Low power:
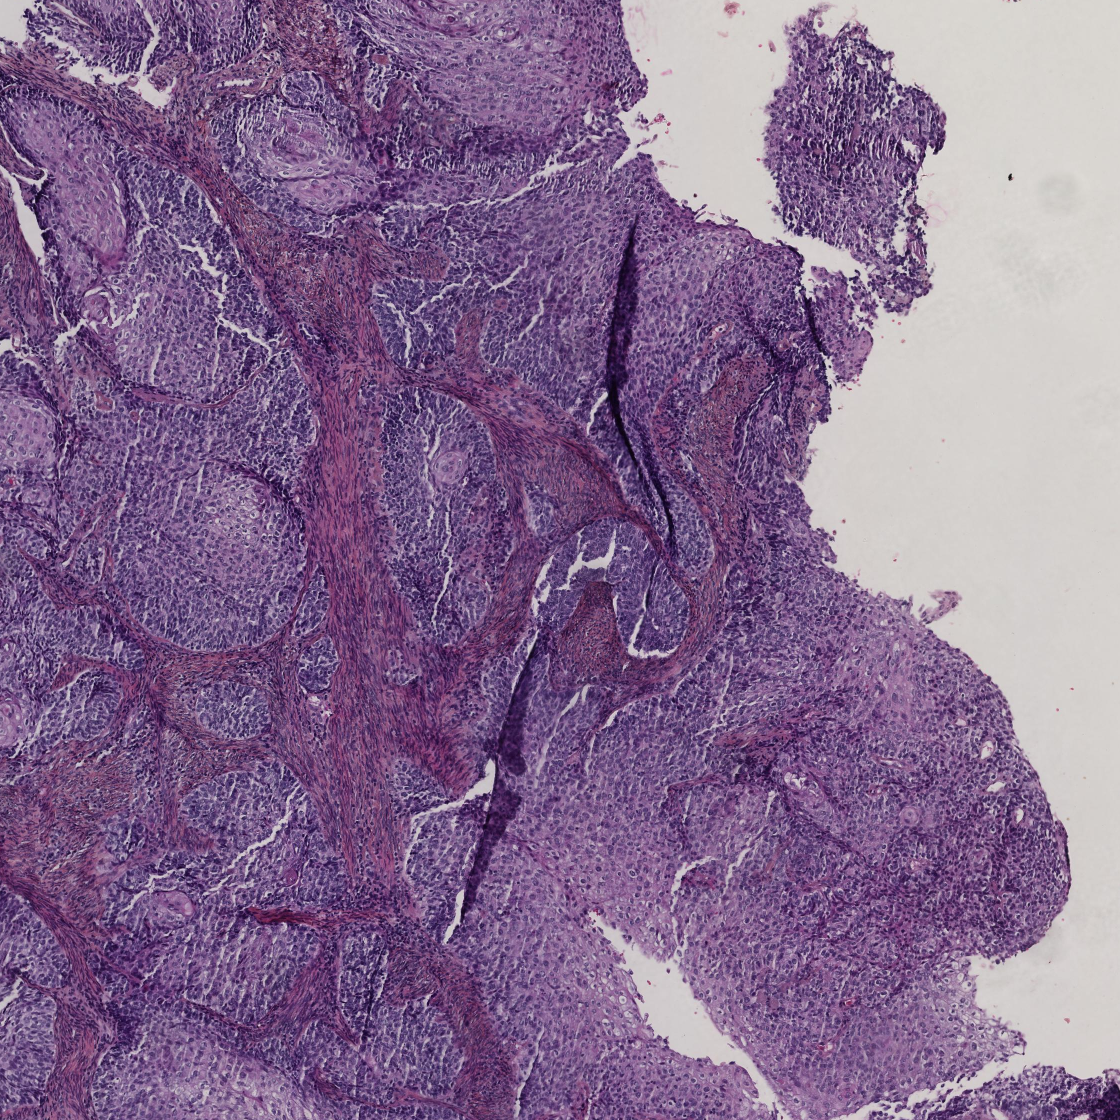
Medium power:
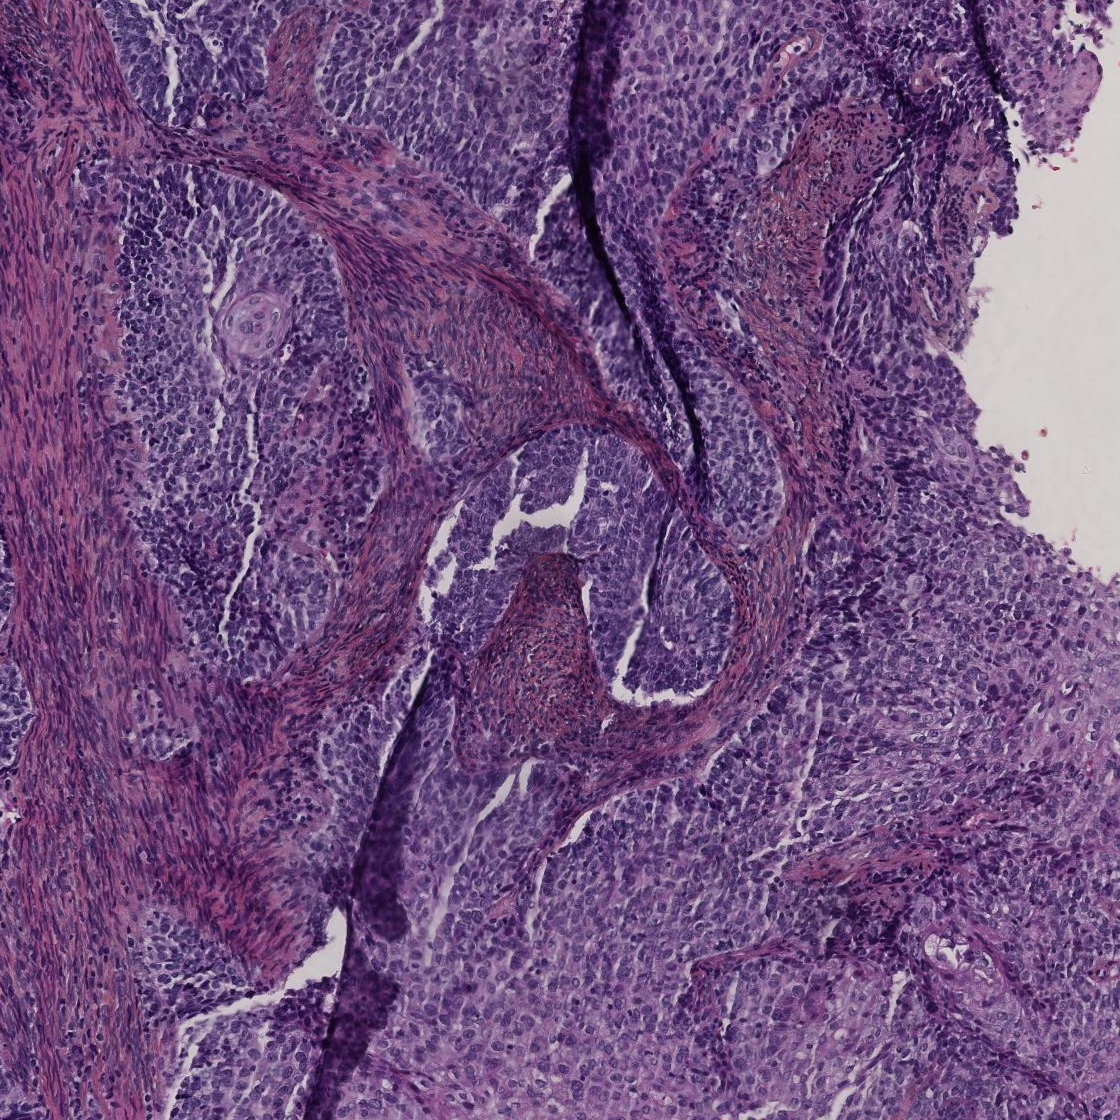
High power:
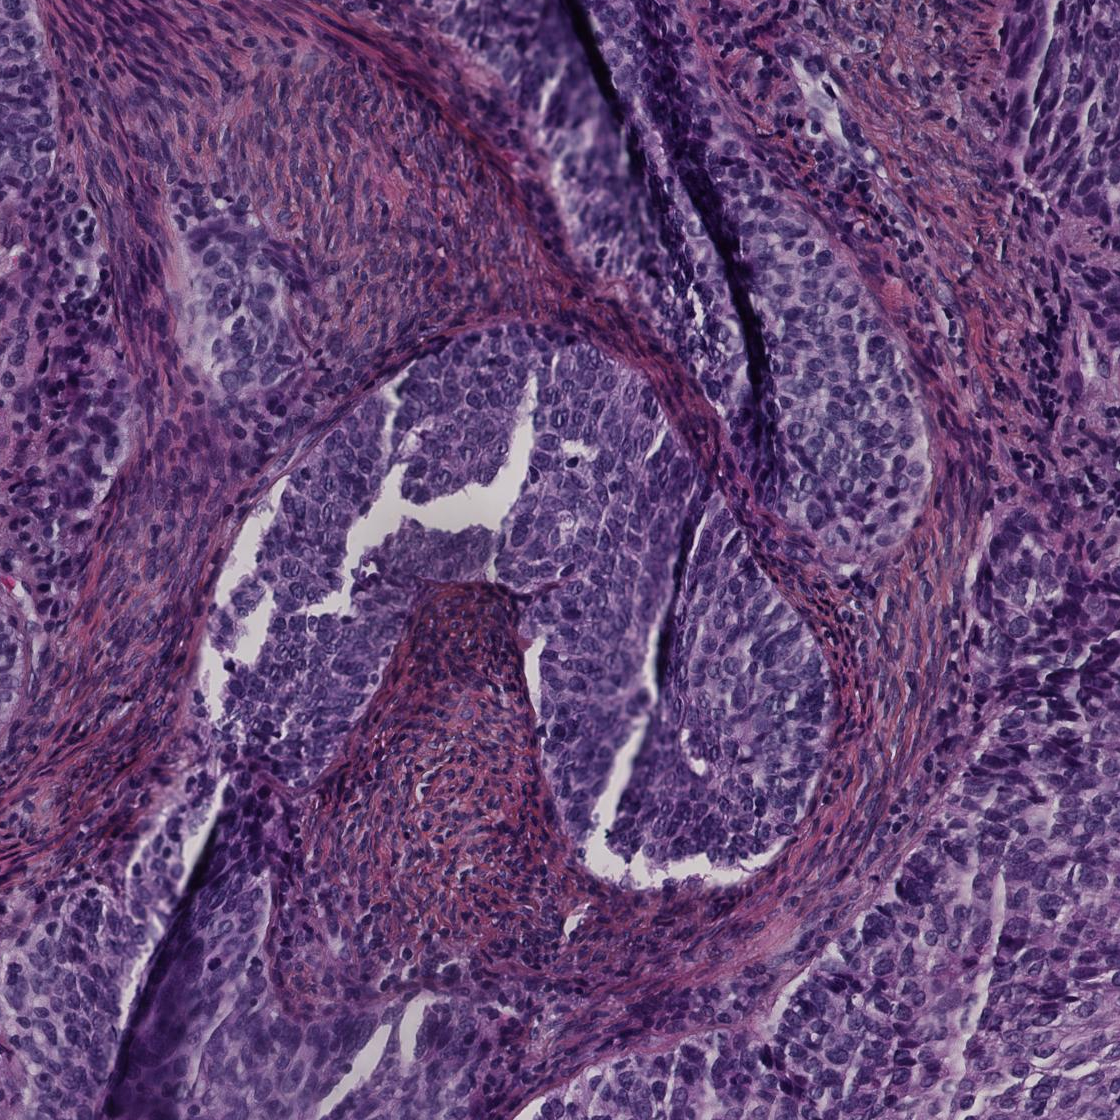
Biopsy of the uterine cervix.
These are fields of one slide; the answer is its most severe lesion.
Invasive squamous carcinoma.